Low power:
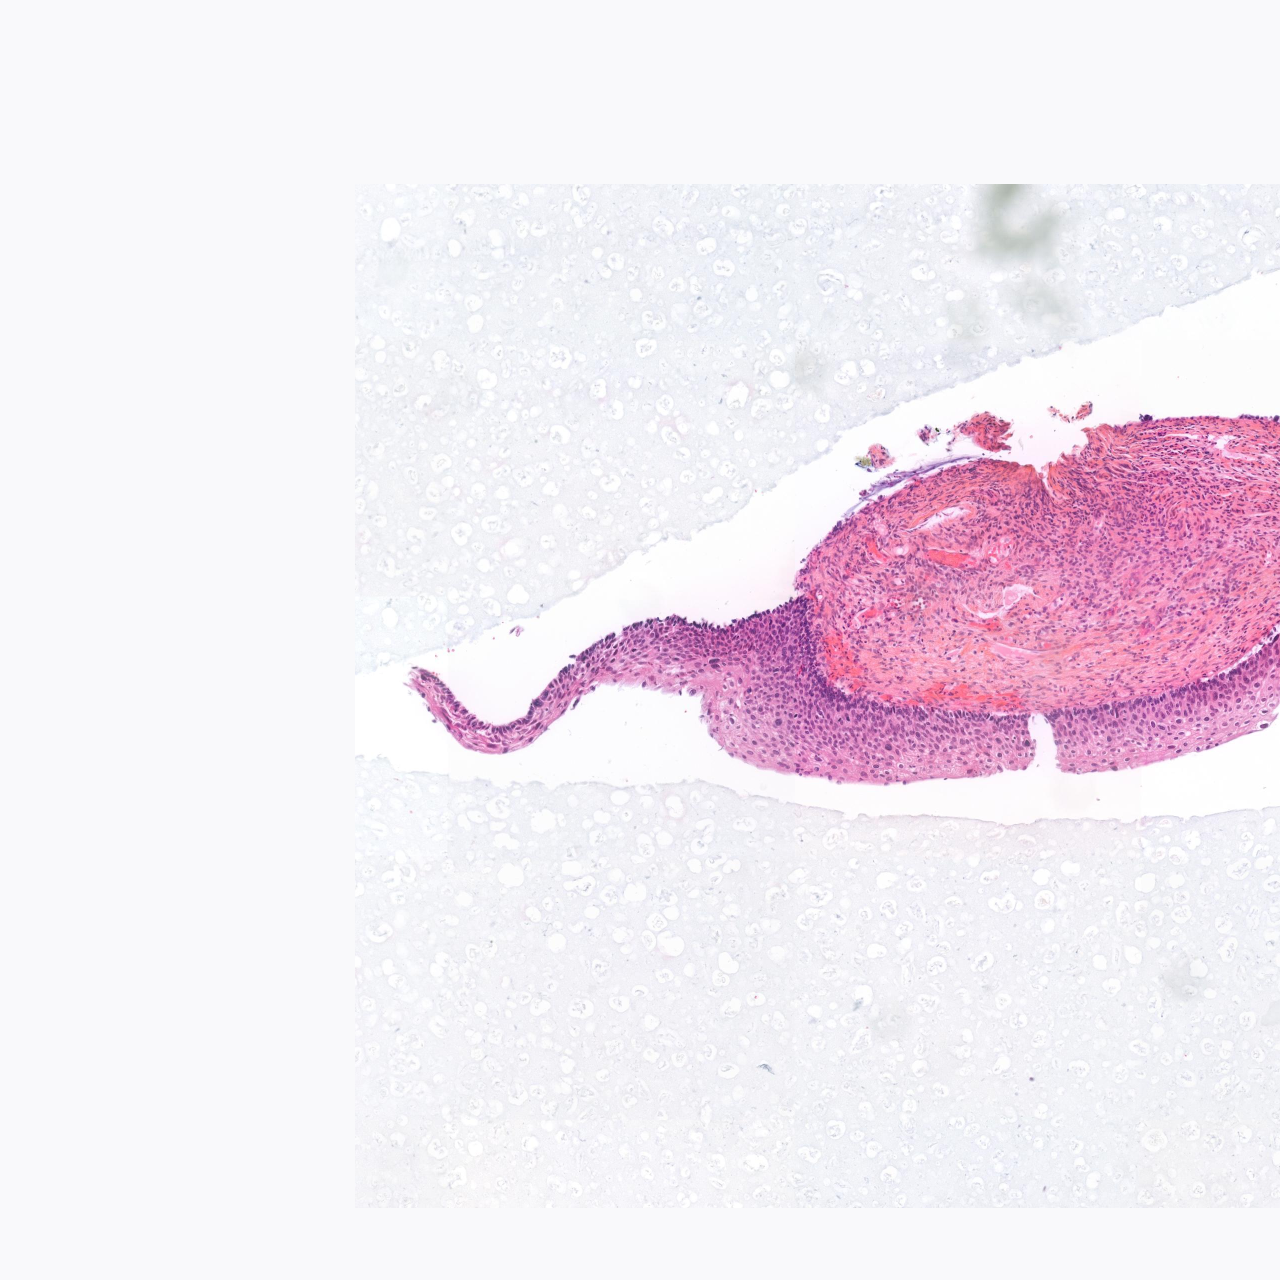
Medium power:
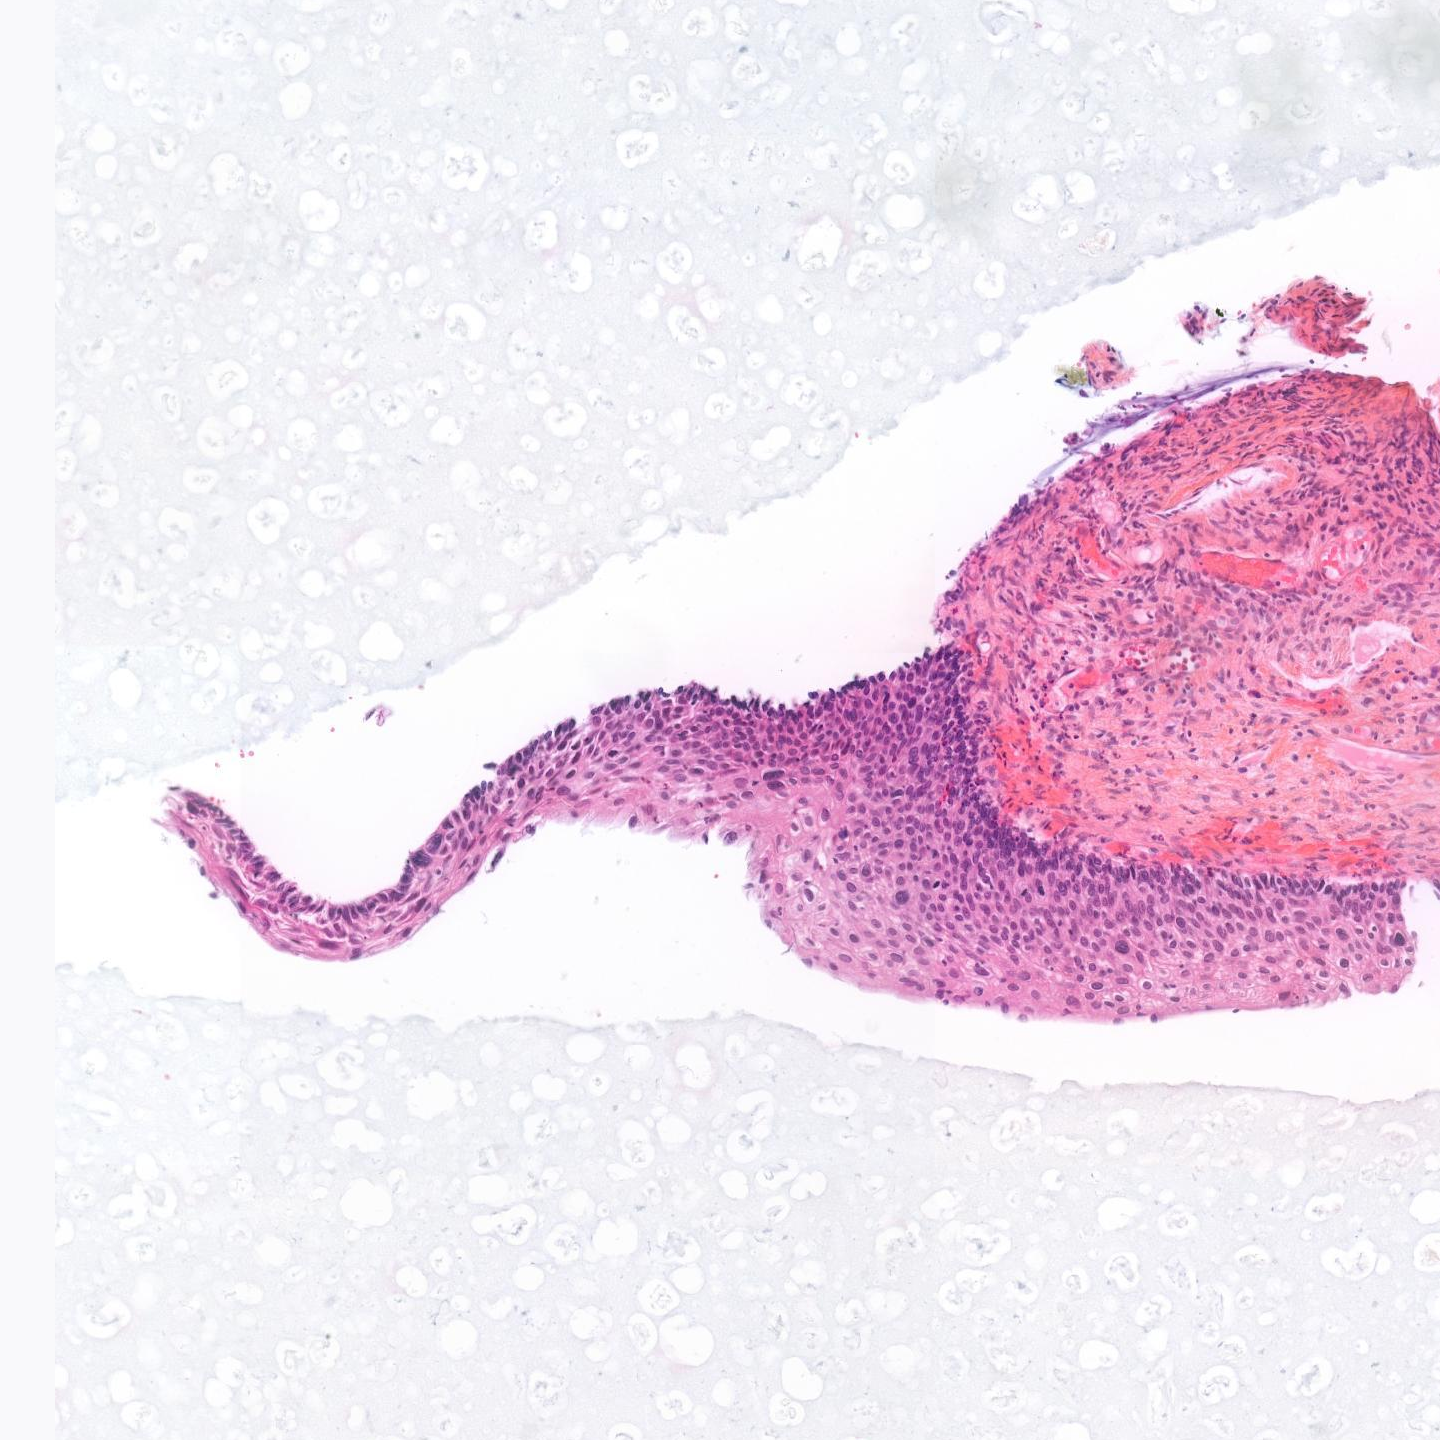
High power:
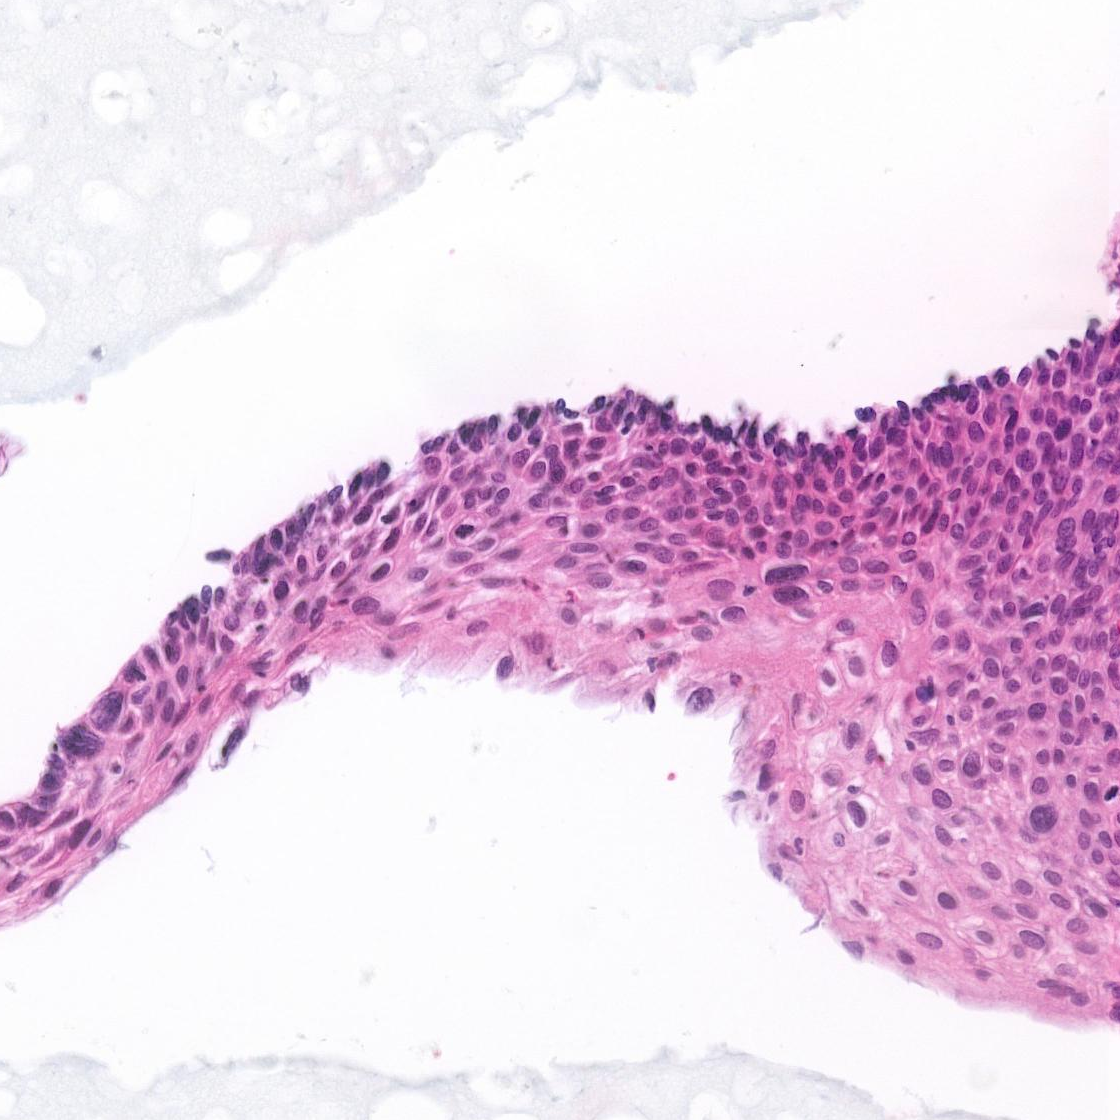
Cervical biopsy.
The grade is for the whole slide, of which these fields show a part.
Slide grade: high-grade squamous intraepithelial lesion.